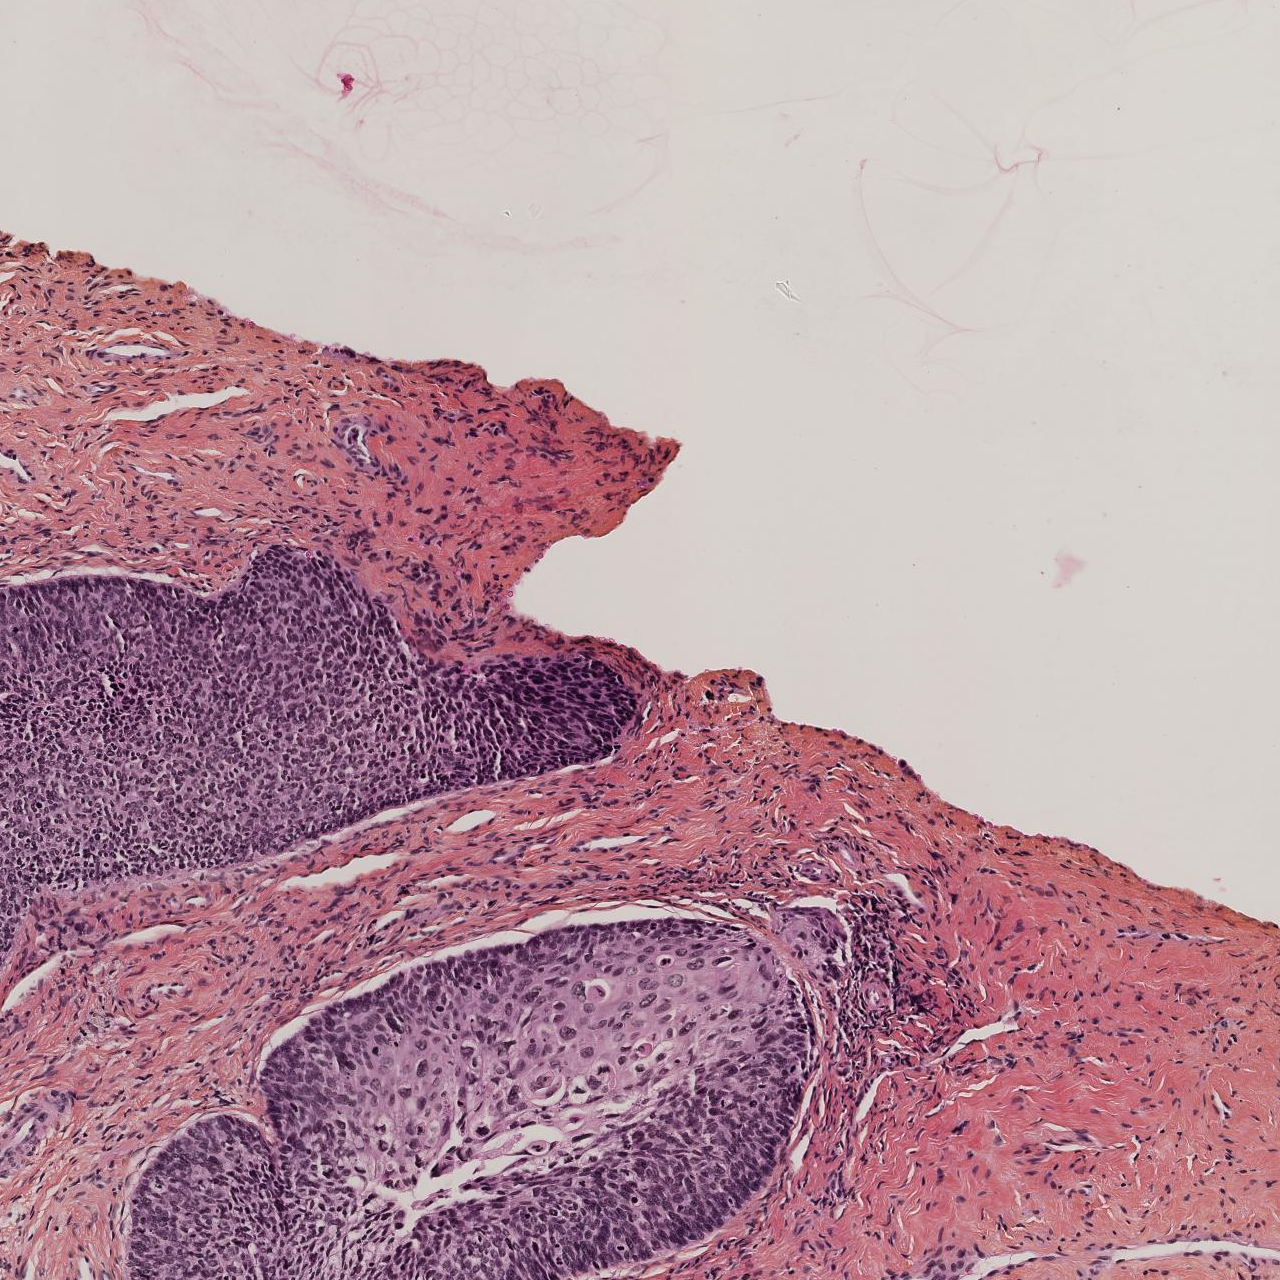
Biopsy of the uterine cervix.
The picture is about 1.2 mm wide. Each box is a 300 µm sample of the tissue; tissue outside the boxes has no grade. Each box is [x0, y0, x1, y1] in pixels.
Invasive squamous carcinoma: [633, 719, 965, 1051]